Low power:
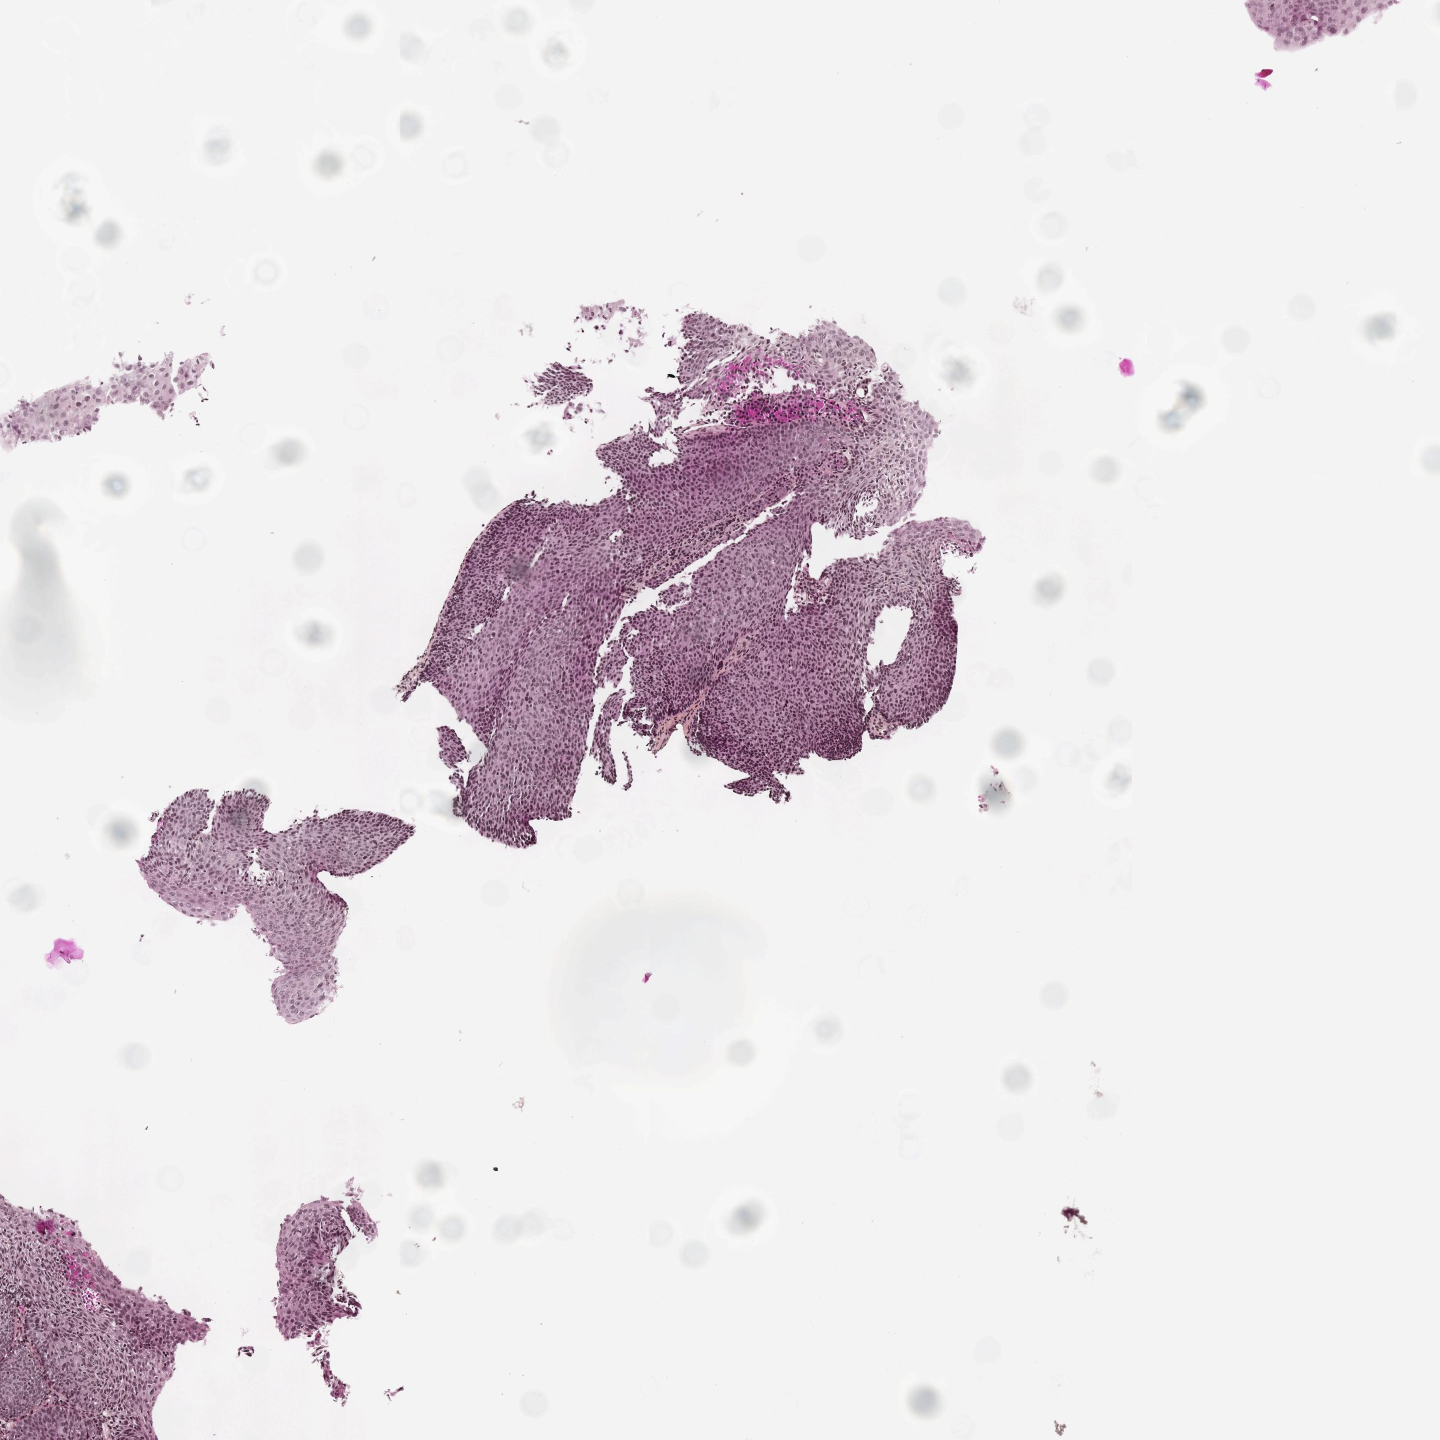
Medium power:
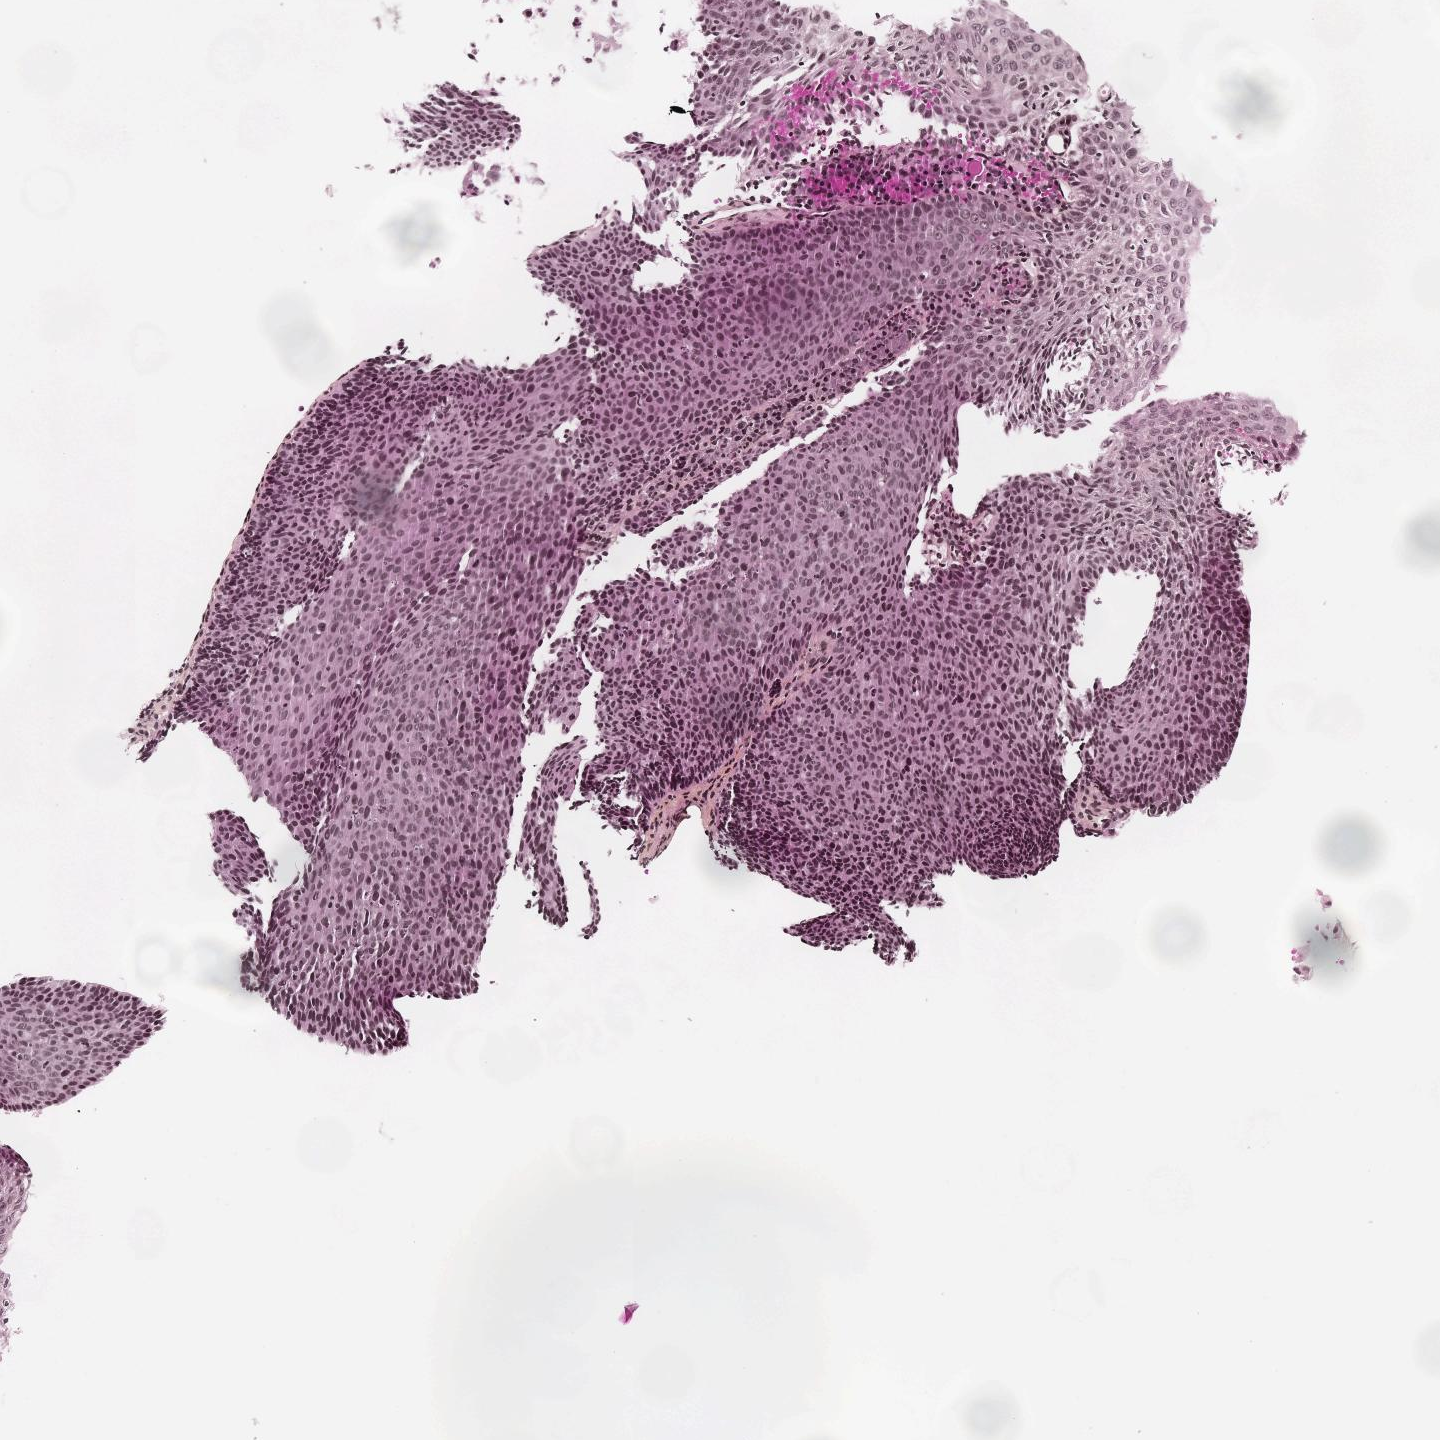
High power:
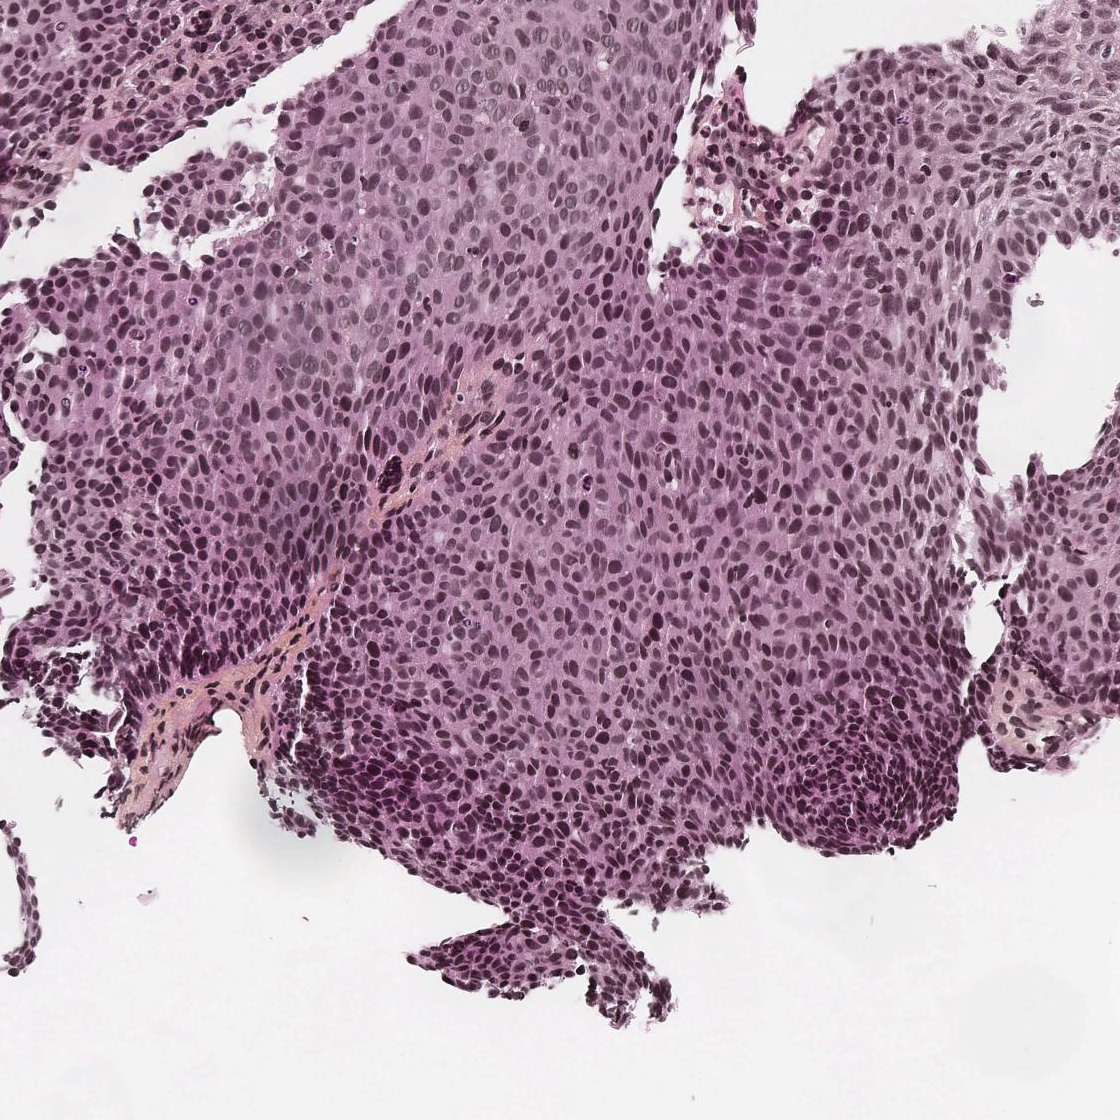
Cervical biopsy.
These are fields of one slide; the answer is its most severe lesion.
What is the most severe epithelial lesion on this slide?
Slide grade: high-grade squamous intraepithelial lesion.